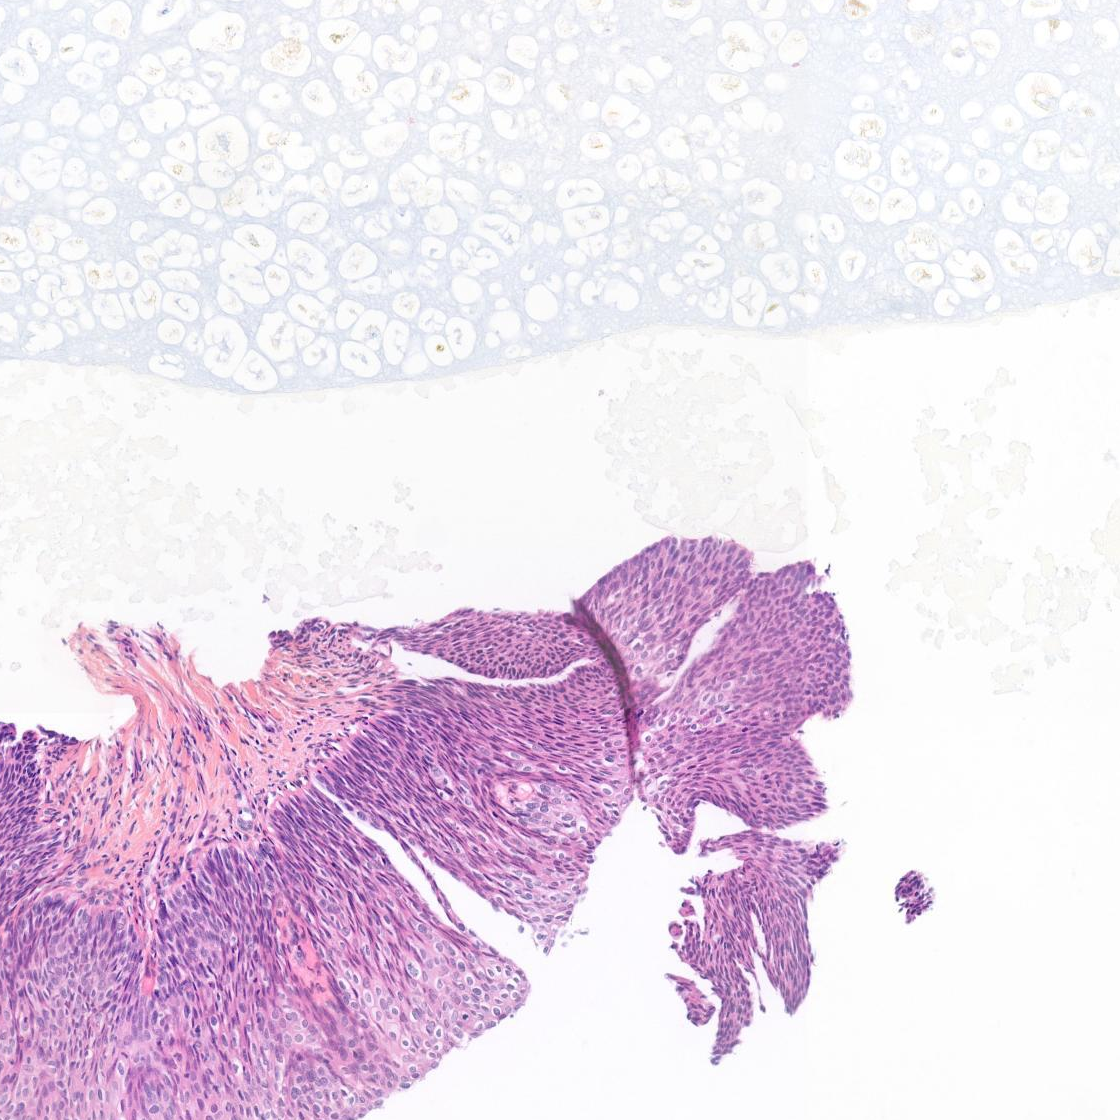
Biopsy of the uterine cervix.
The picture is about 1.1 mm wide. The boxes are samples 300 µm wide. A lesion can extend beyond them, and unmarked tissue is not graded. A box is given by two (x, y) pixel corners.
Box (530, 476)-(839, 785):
HSIL (high-grade squamous intraepithelial lesion).
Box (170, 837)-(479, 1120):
HSIL (high-grade squamous intraepithelial lesion).